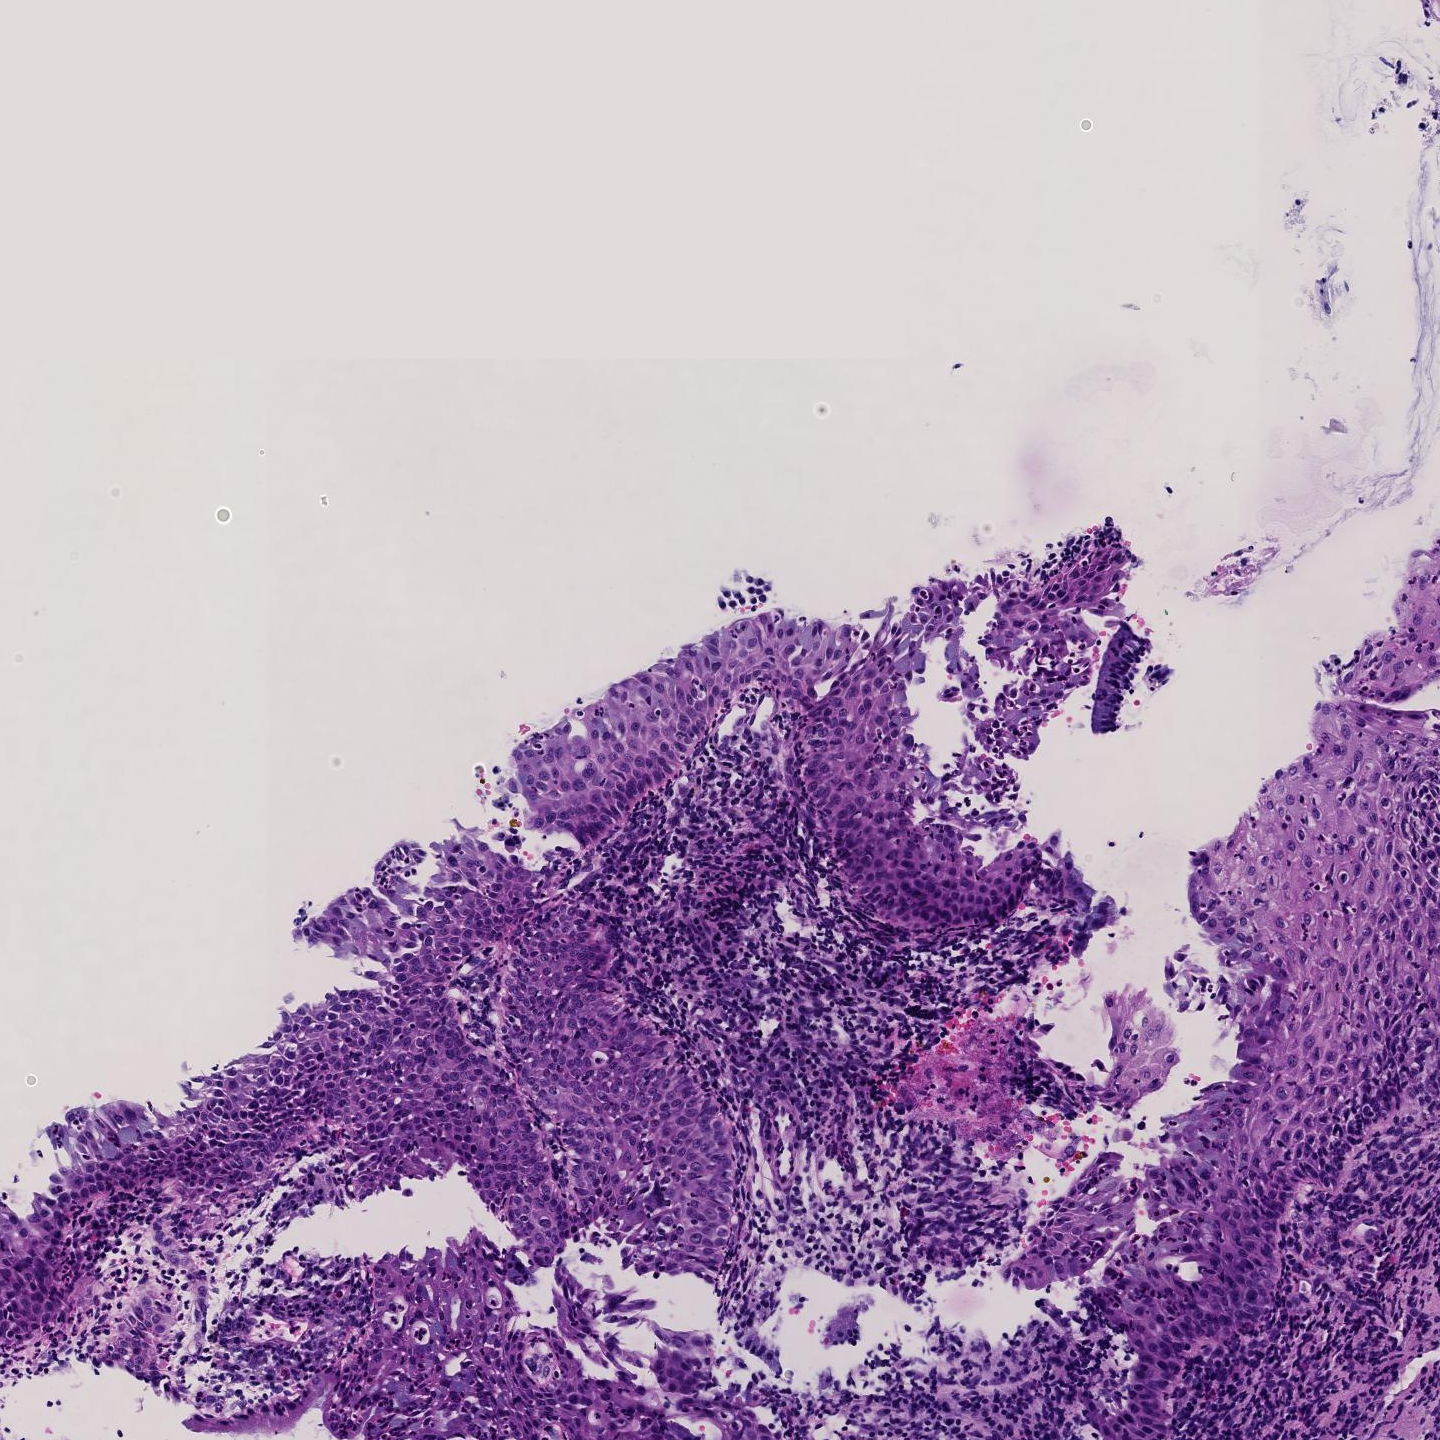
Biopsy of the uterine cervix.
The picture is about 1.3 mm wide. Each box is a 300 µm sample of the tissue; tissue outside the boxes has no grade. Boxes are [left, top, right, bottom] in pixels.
Benign: [487, 625, 818, 957]; [1210, 953, 1440, 1285]